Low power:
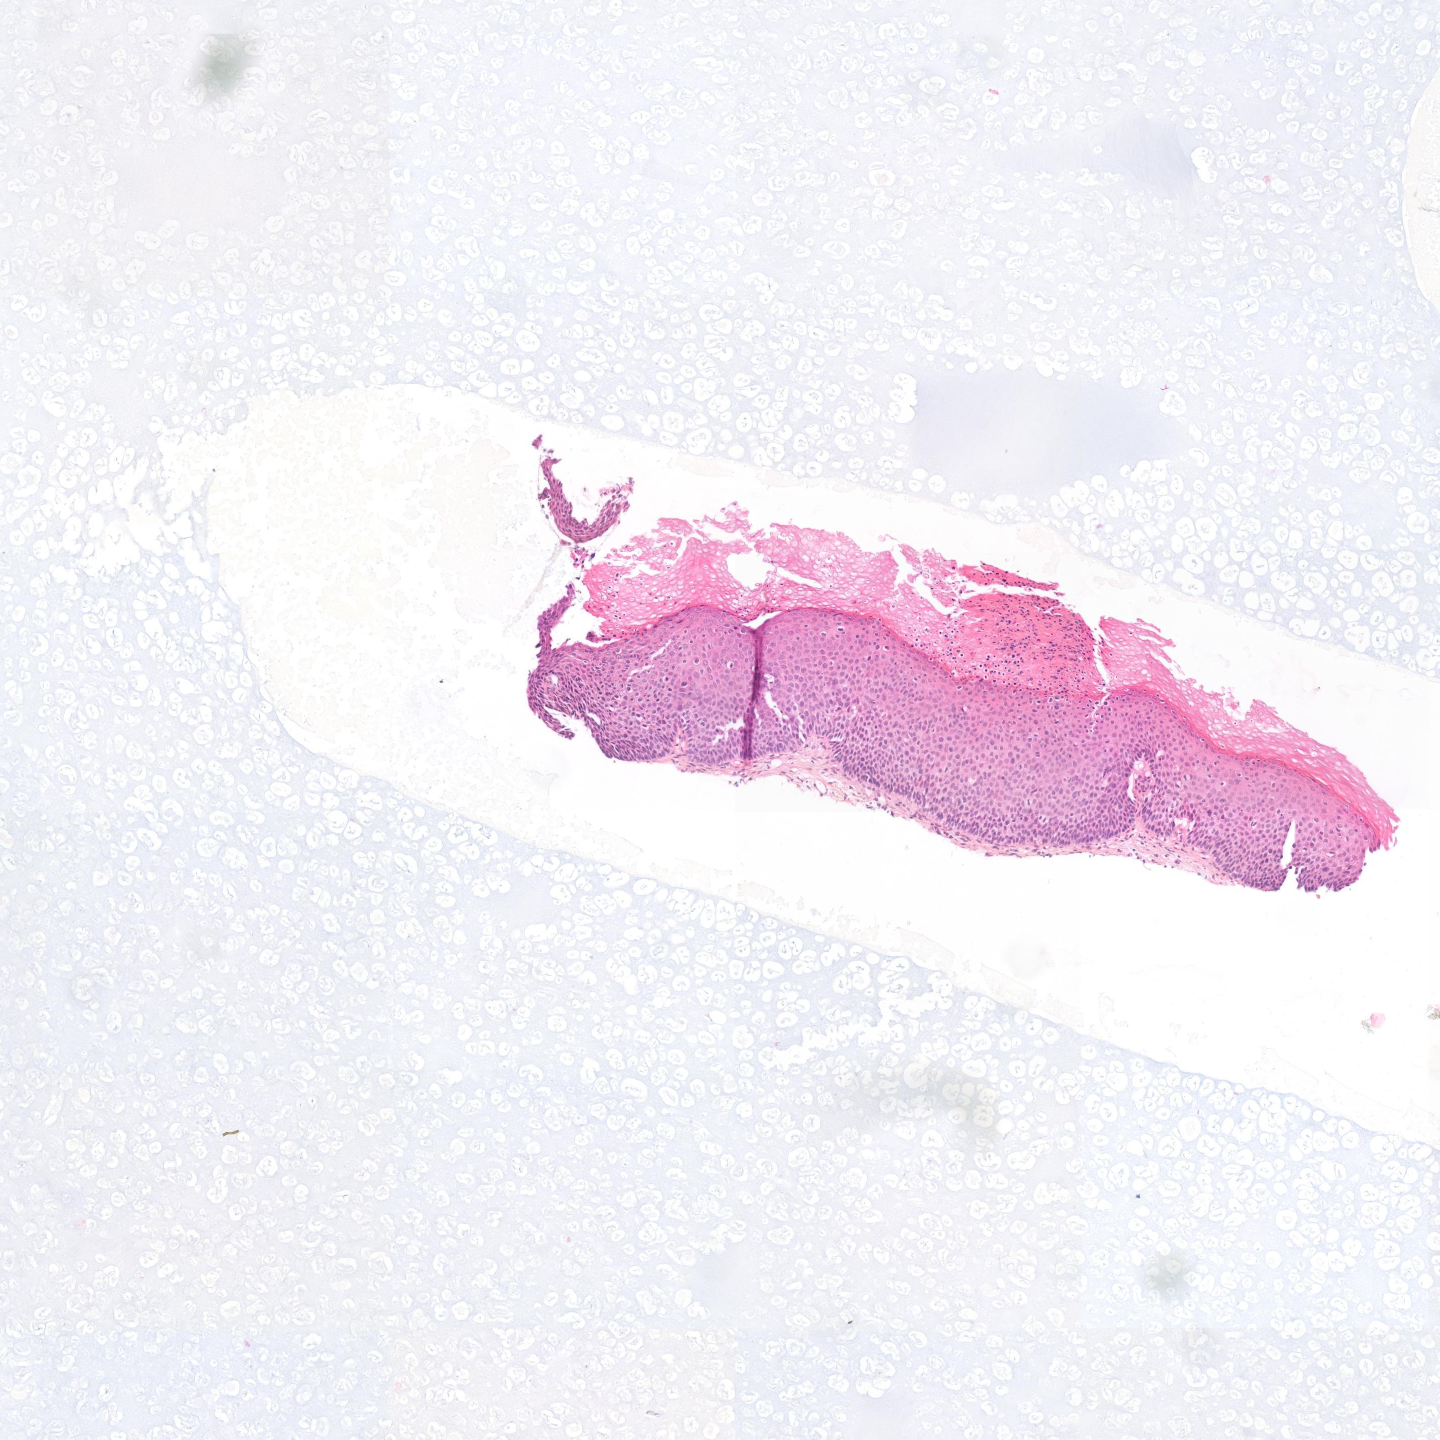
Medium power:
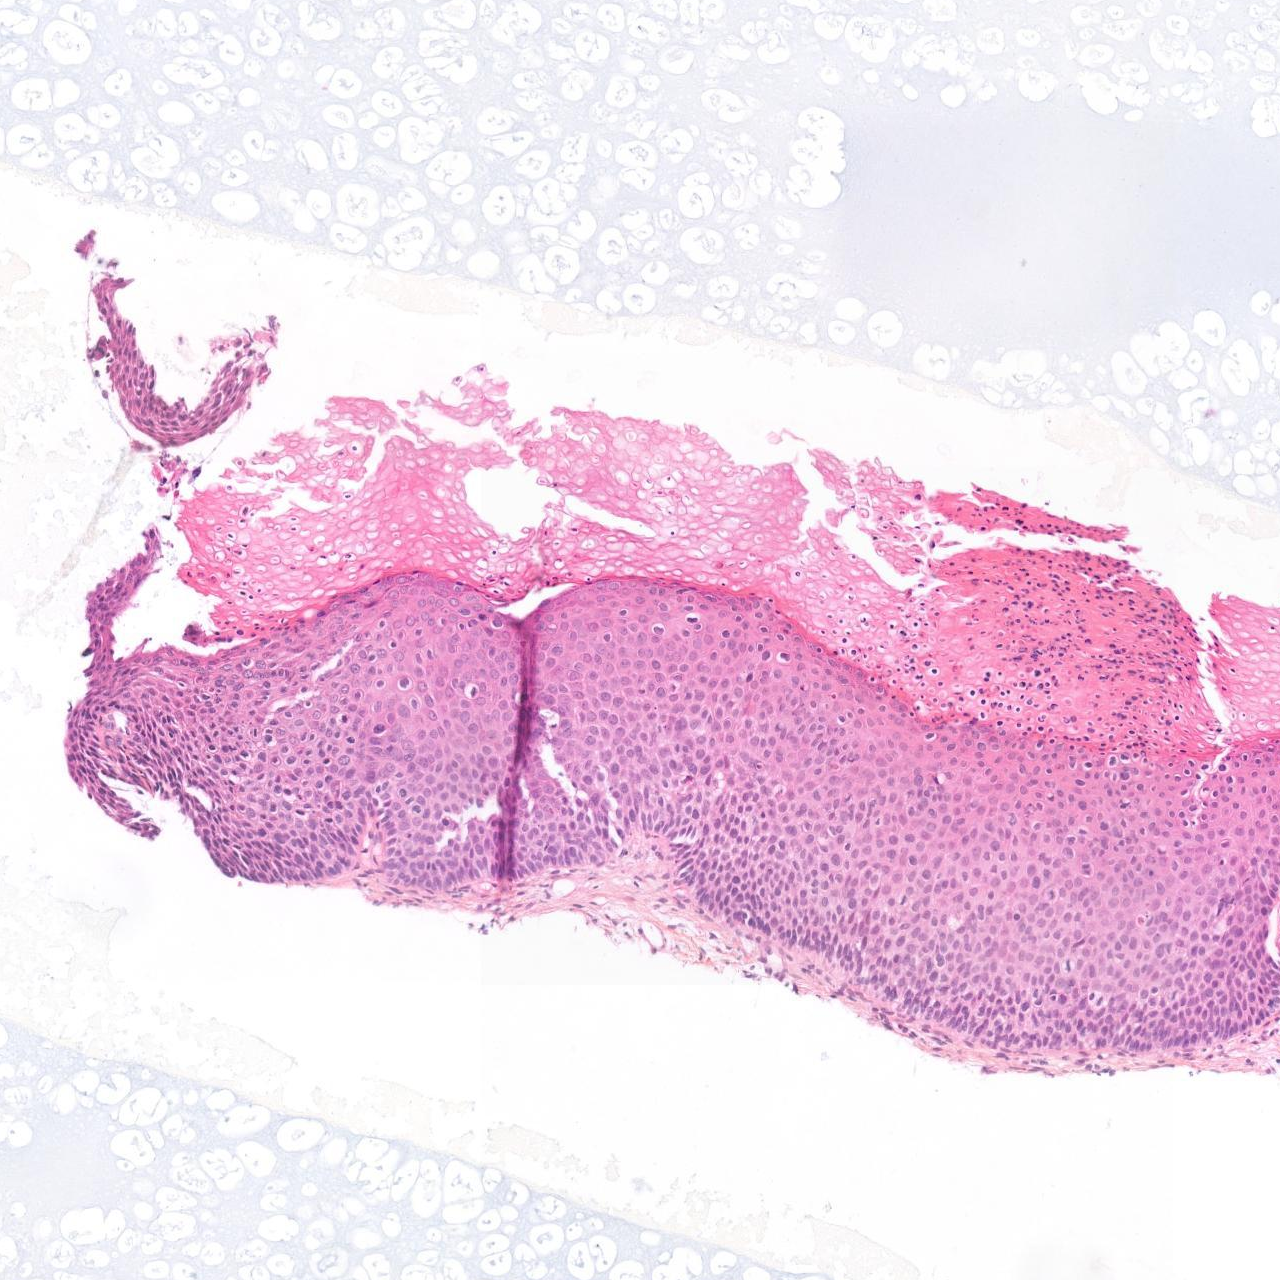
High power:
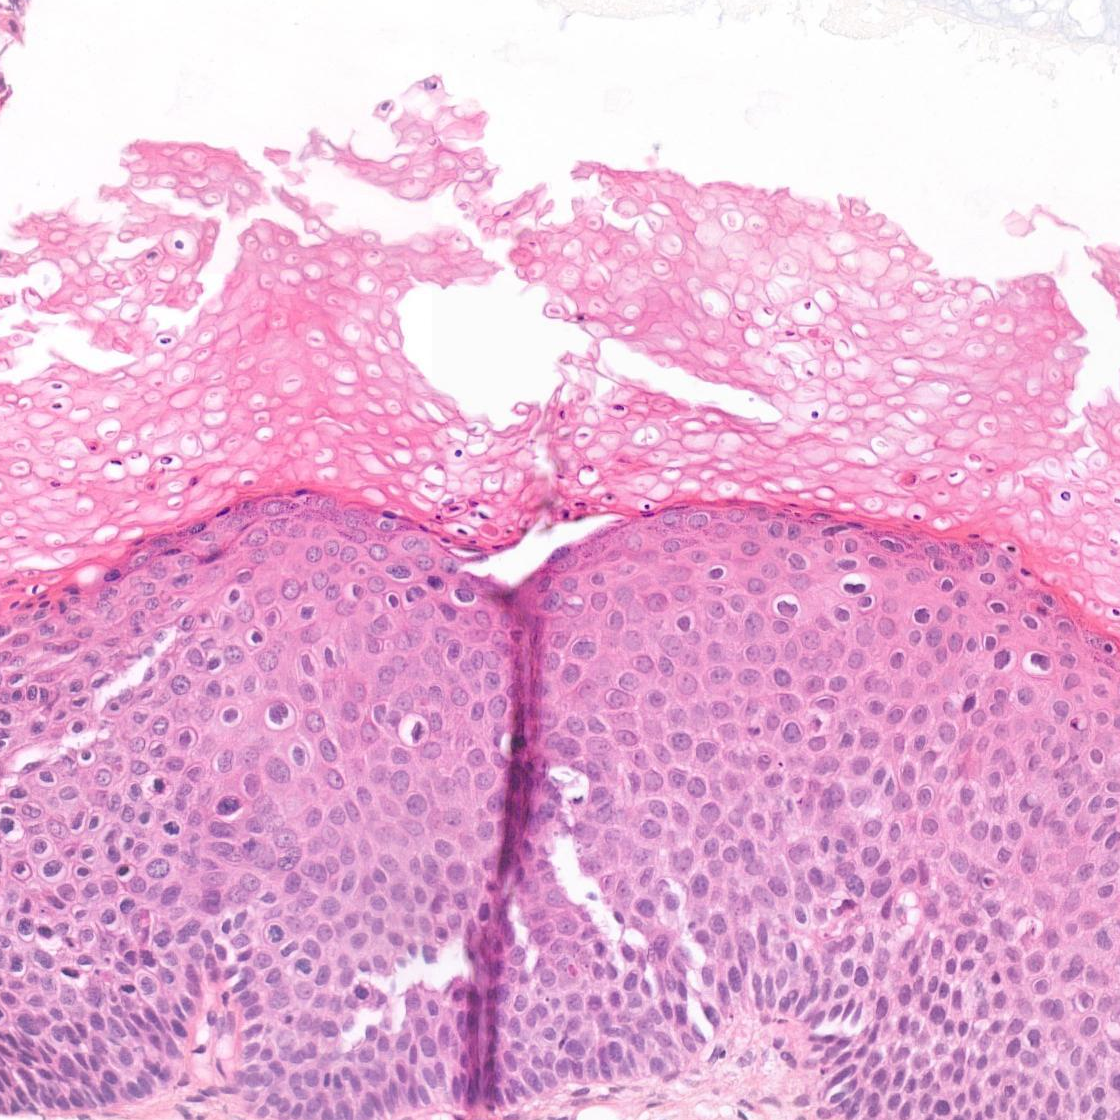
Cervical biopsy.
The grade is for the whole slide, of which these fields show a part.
Most severe finding on the slide: HSIL (high-grade squamous intraepithelial lesion).